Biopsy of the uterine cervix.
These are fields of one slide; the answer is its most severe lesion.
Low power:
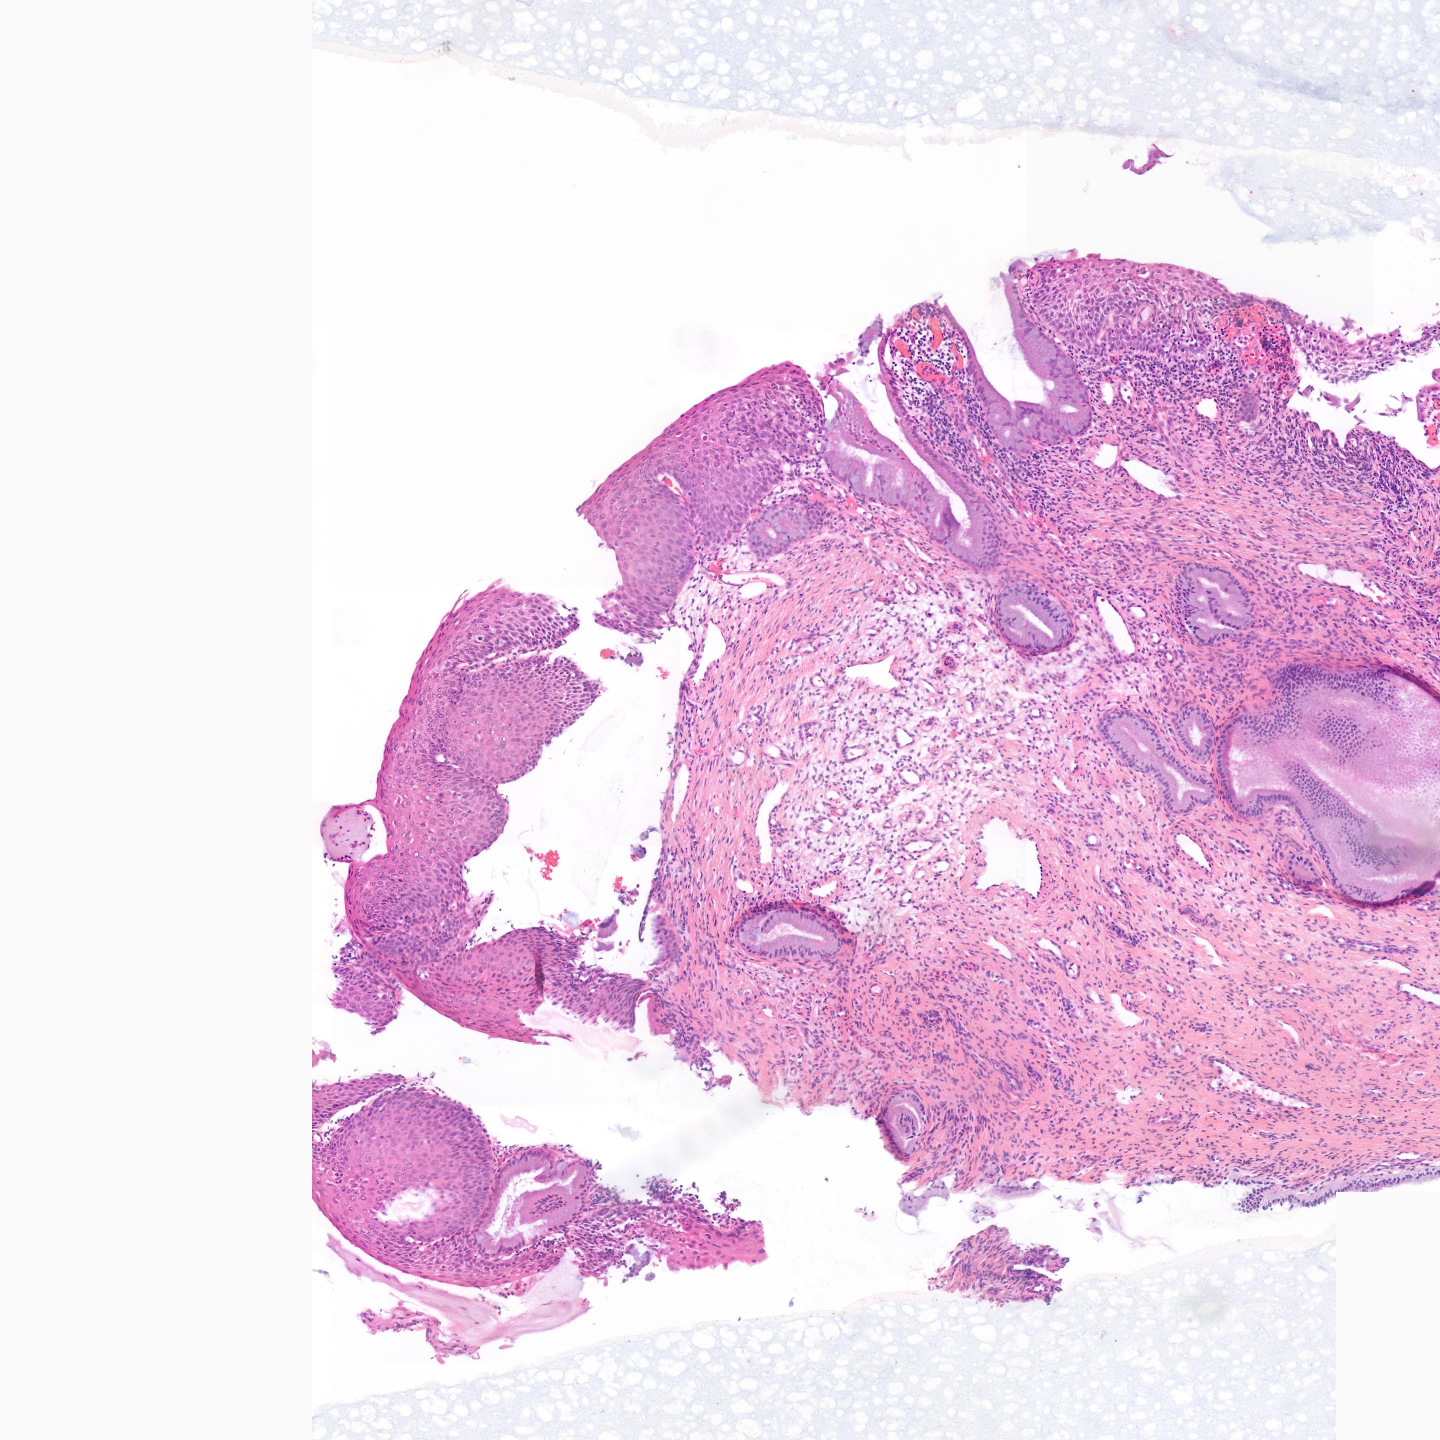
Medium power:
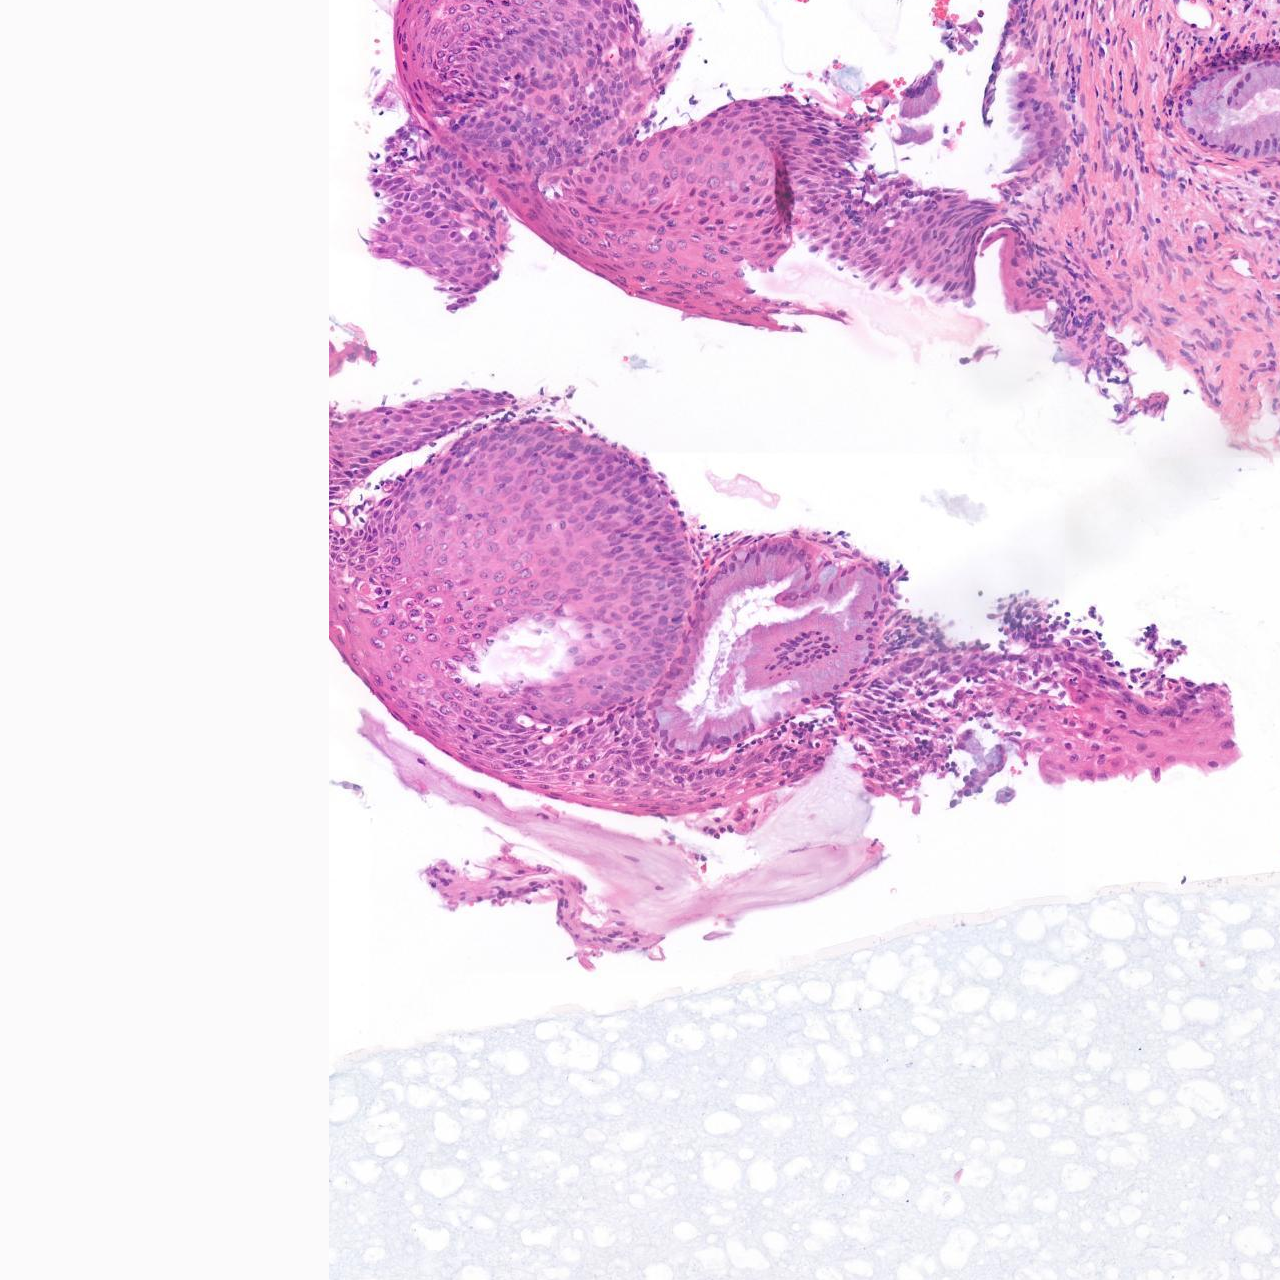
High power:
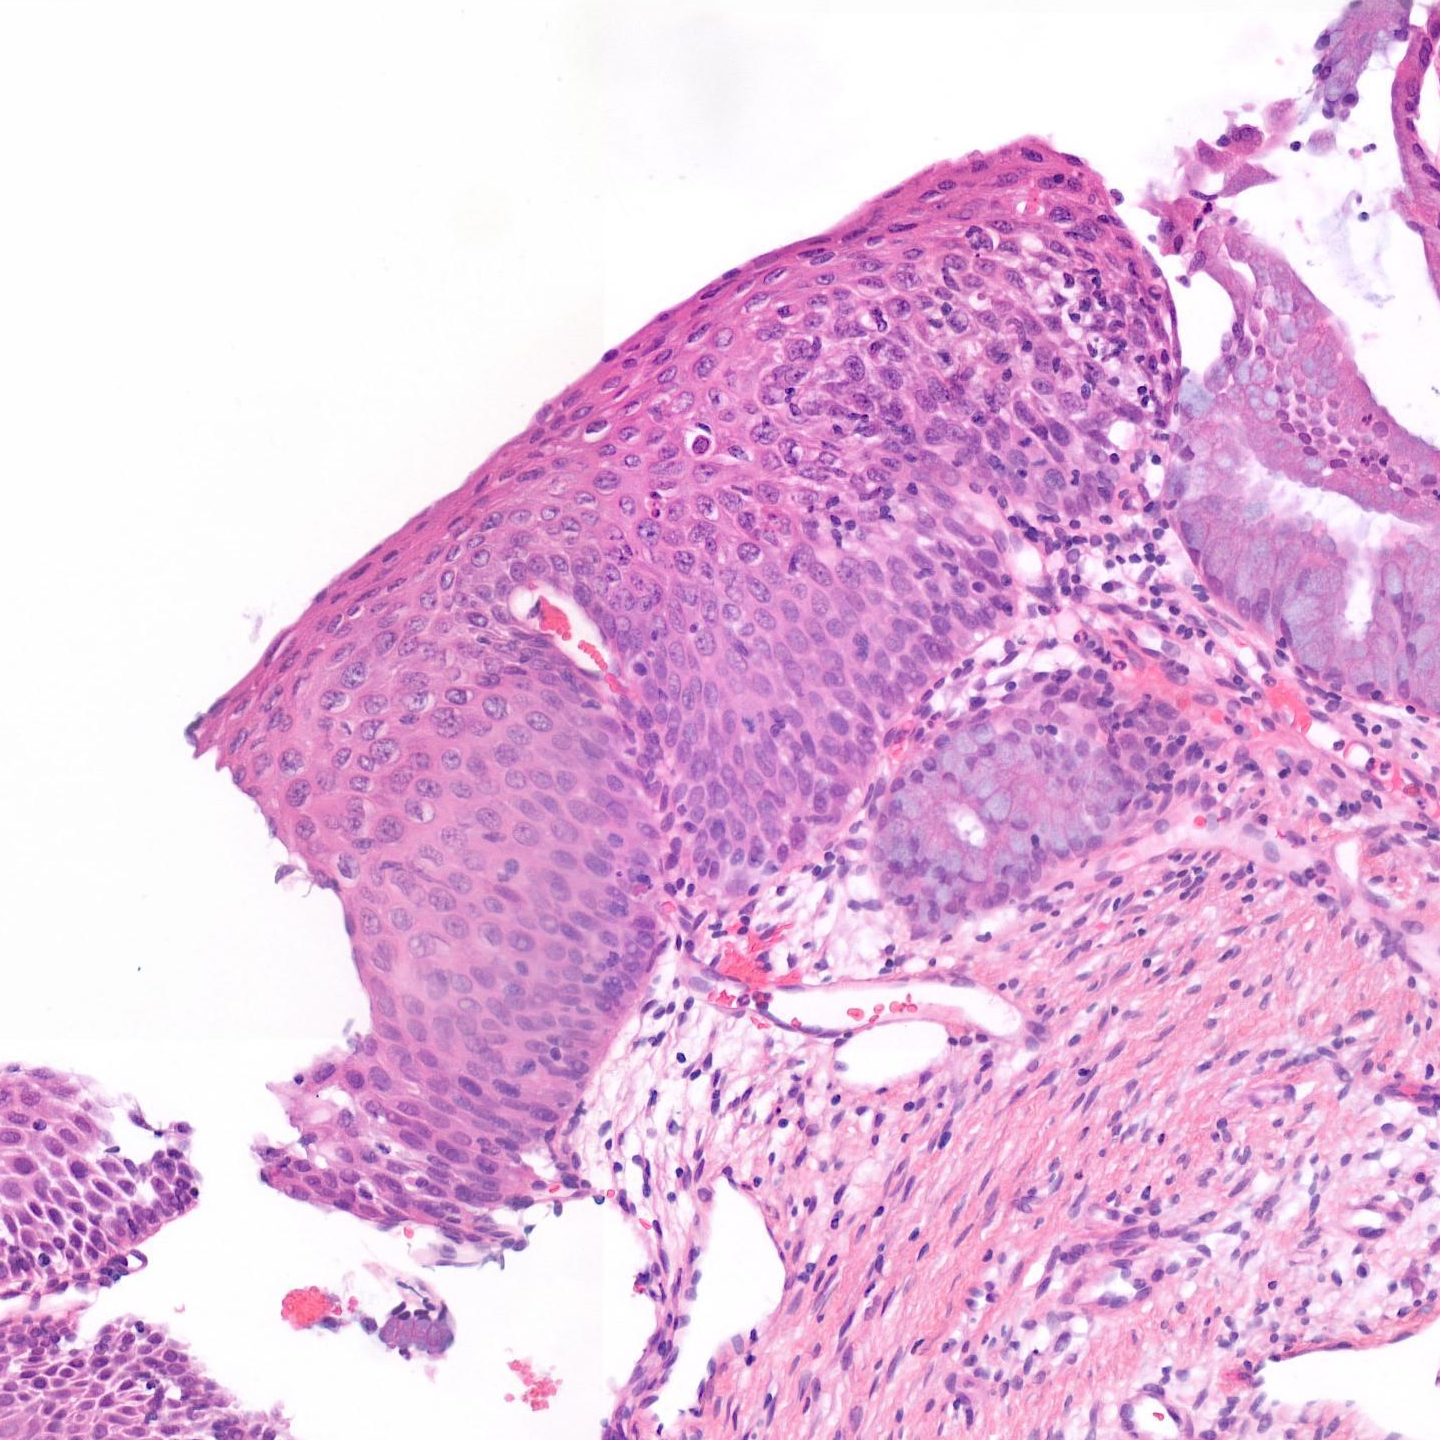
Slide grade: high-grade squamous intraepithelial lesion.